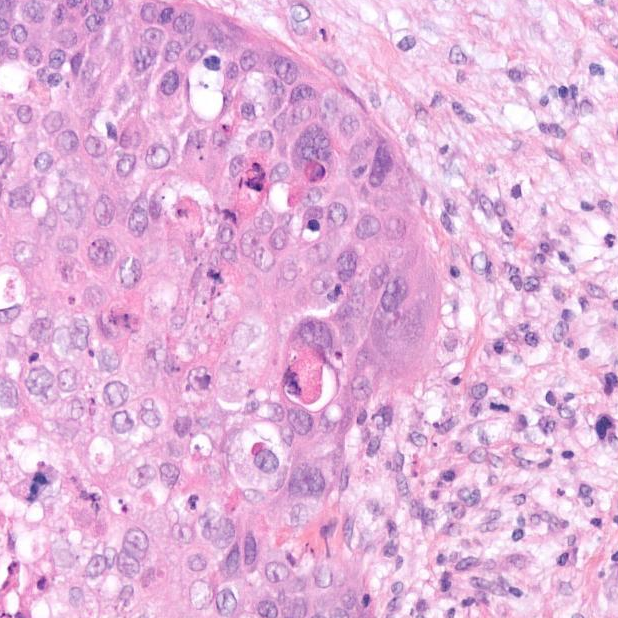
Cervical biopsy.
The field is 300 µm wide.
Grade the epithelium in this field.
Invasive cancer (squamous carcinoma).